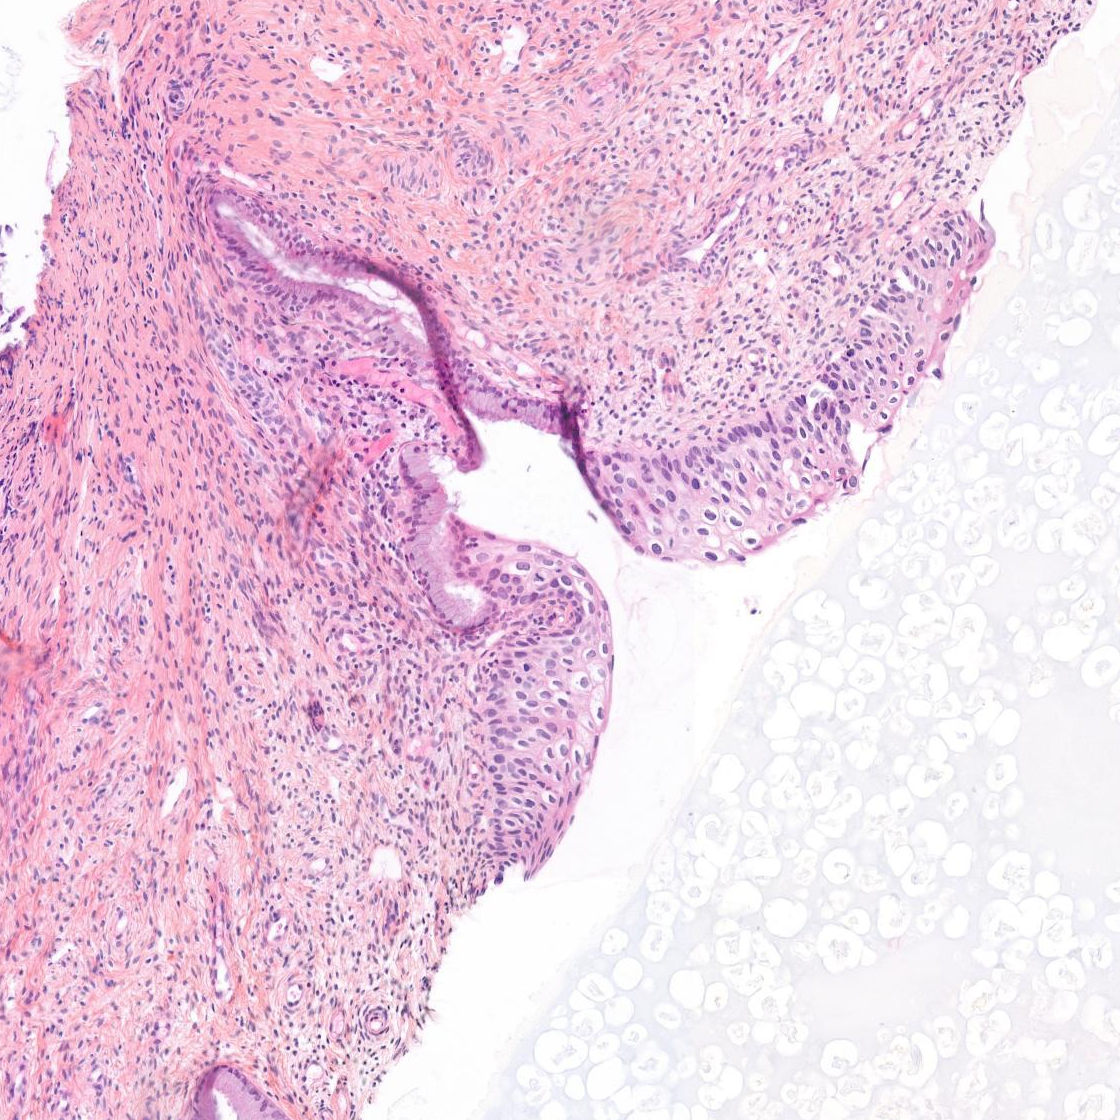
Cervical biopsy.
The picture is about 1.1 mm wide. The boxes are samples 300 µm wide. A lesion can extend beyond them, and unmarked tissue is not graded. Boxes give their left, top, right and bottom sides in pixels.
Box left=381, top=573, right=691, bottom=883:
Low-grade squamous intraepithelial lesion.
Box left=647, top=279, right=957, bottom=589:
Low-grade squamous intraepithelial lesion.